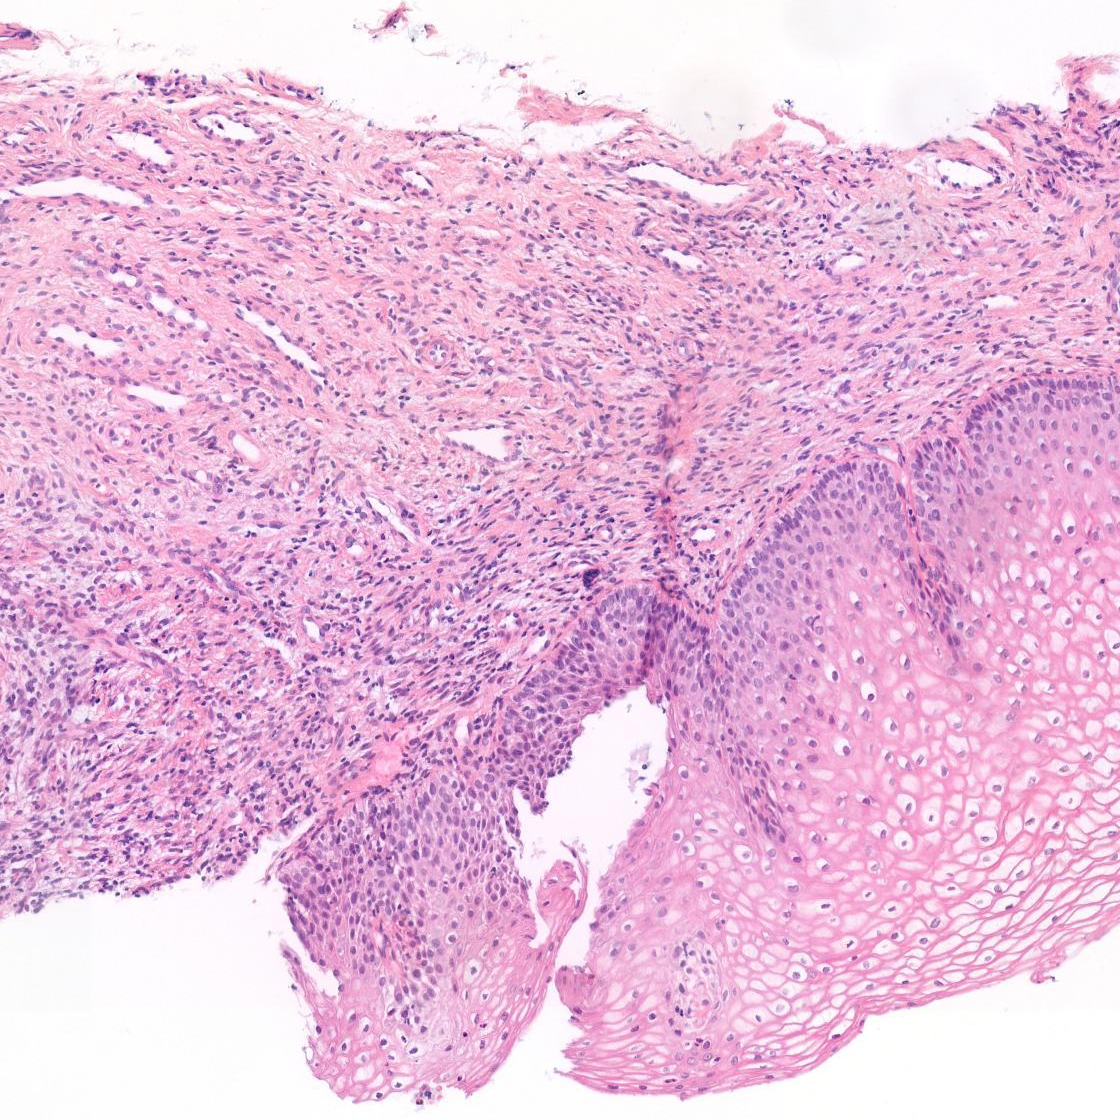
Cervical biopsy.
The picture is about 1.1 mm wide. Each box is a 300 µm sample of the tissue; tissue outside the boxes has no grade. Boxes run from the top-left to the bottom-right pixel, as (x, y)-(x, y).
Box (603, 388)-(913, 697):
Low-grade squamous intraepithelial lesion.
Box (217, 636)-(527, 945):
Low-grade squamous intraepithelial lesion.